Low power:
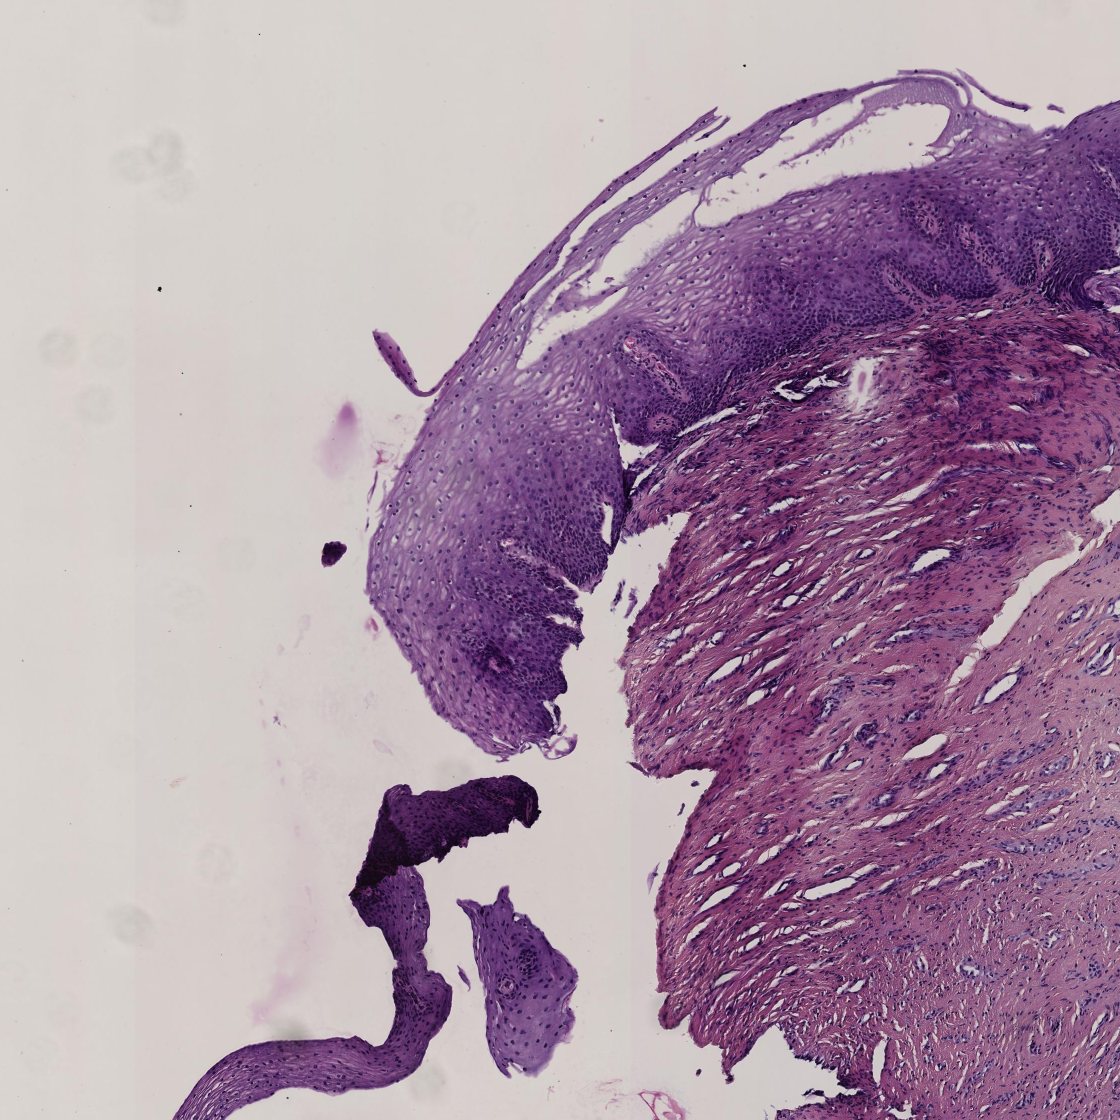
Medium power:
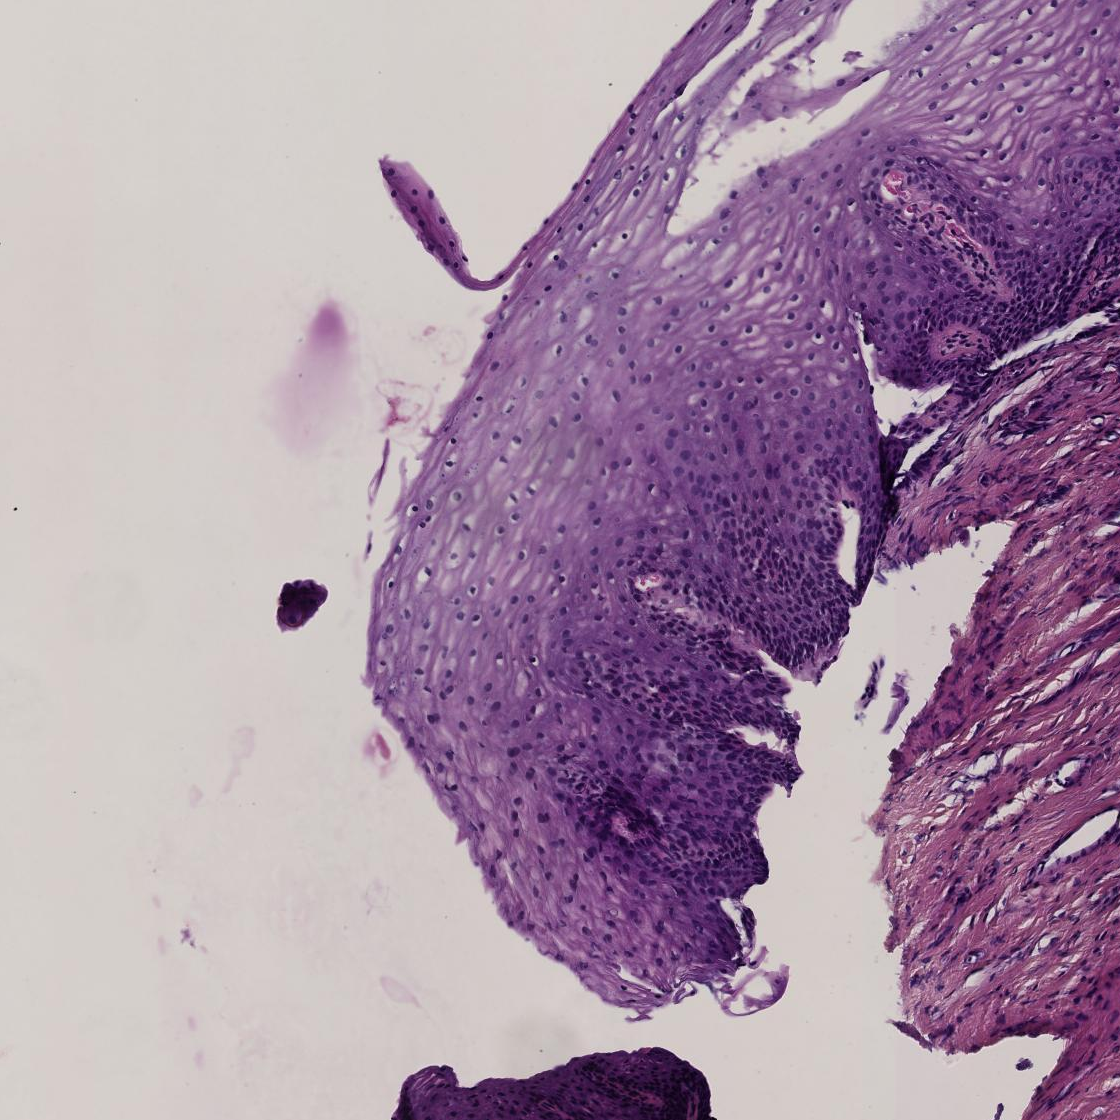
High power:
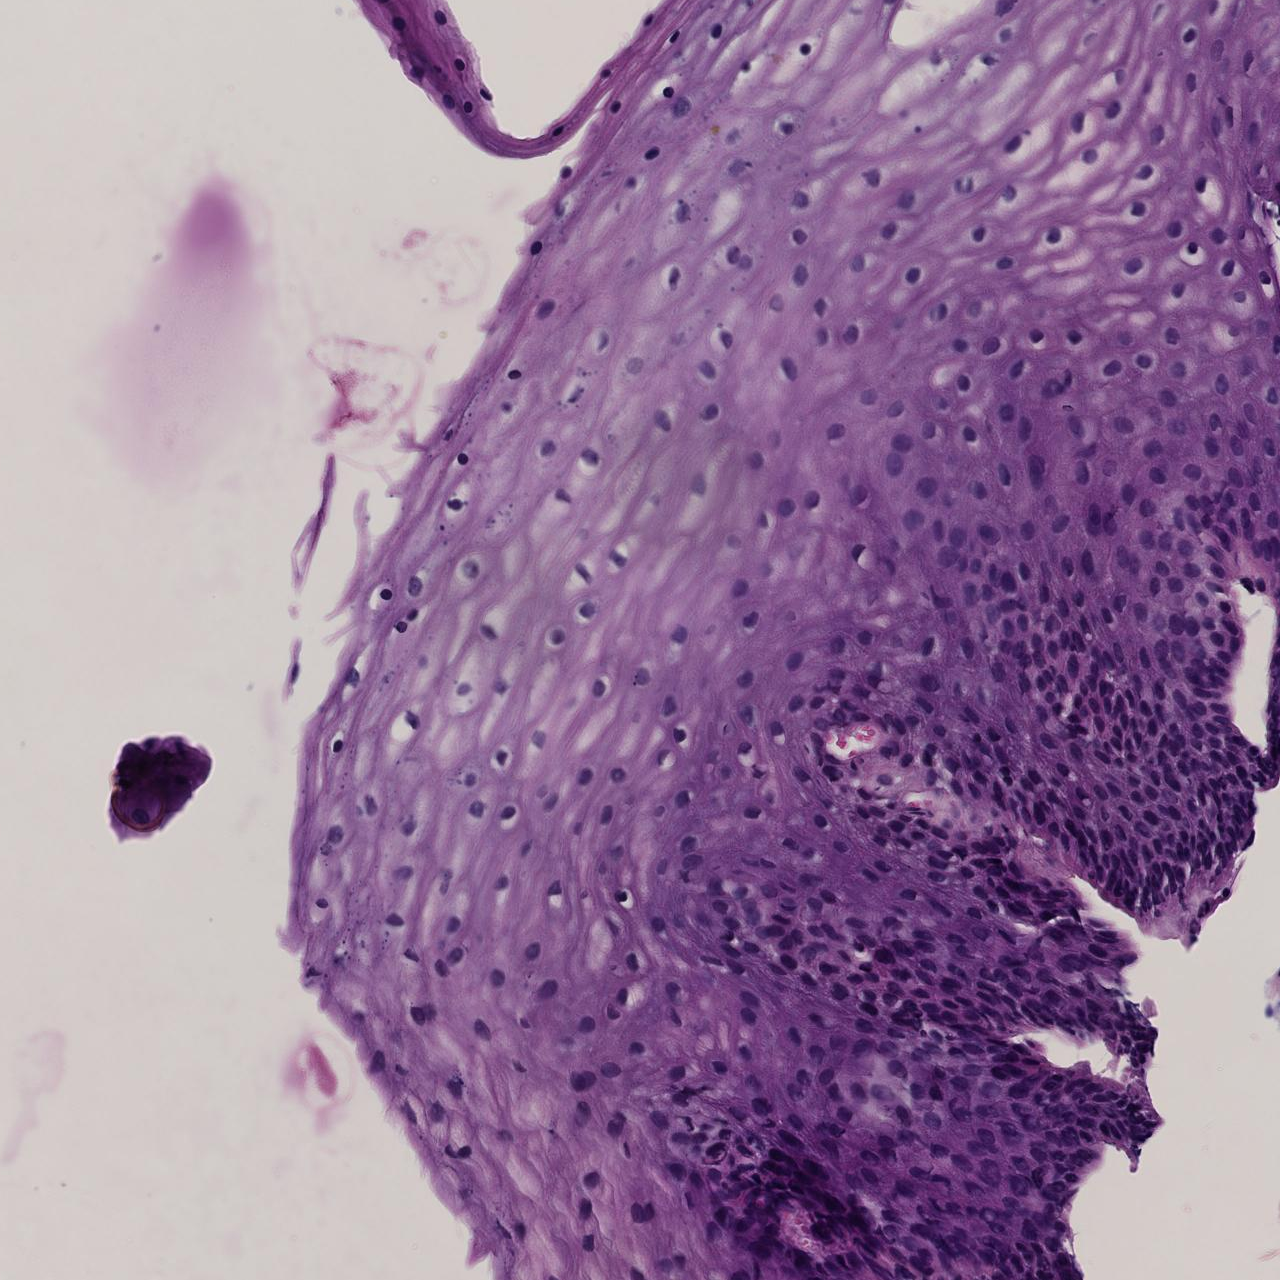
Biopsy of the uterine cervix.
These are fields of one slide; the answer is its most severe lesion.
Benign.